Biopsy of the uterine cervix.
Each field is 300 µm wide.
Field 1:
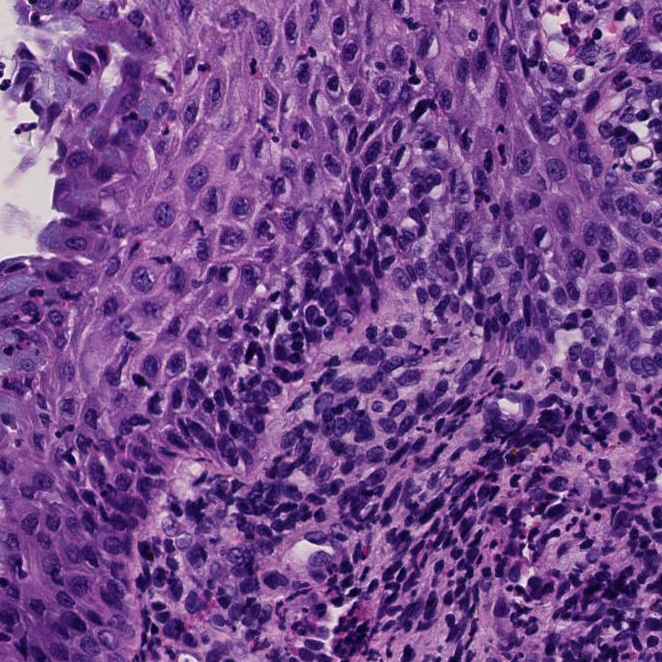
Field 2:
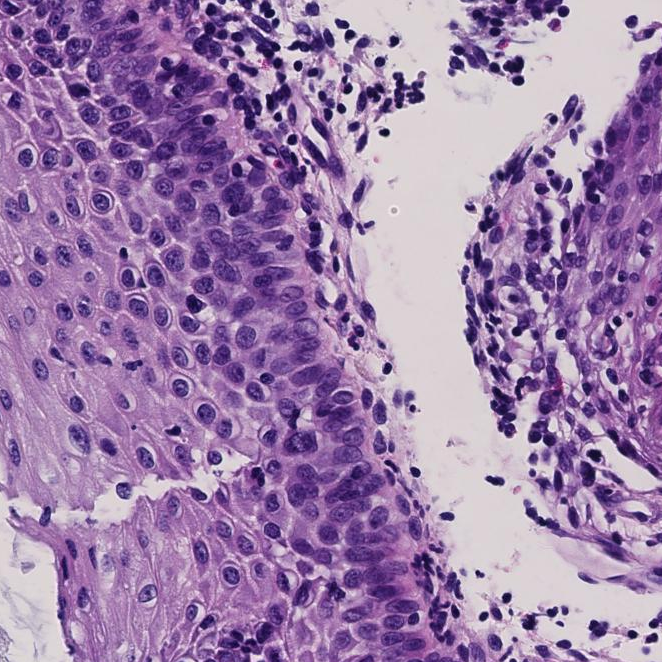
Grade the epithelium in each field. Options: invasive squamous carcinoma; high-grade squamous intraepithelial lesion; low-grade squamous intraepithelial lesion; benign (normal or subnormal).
Field 1: benign (normal or subnormal).
Field 2: benign (normal or subnormal).